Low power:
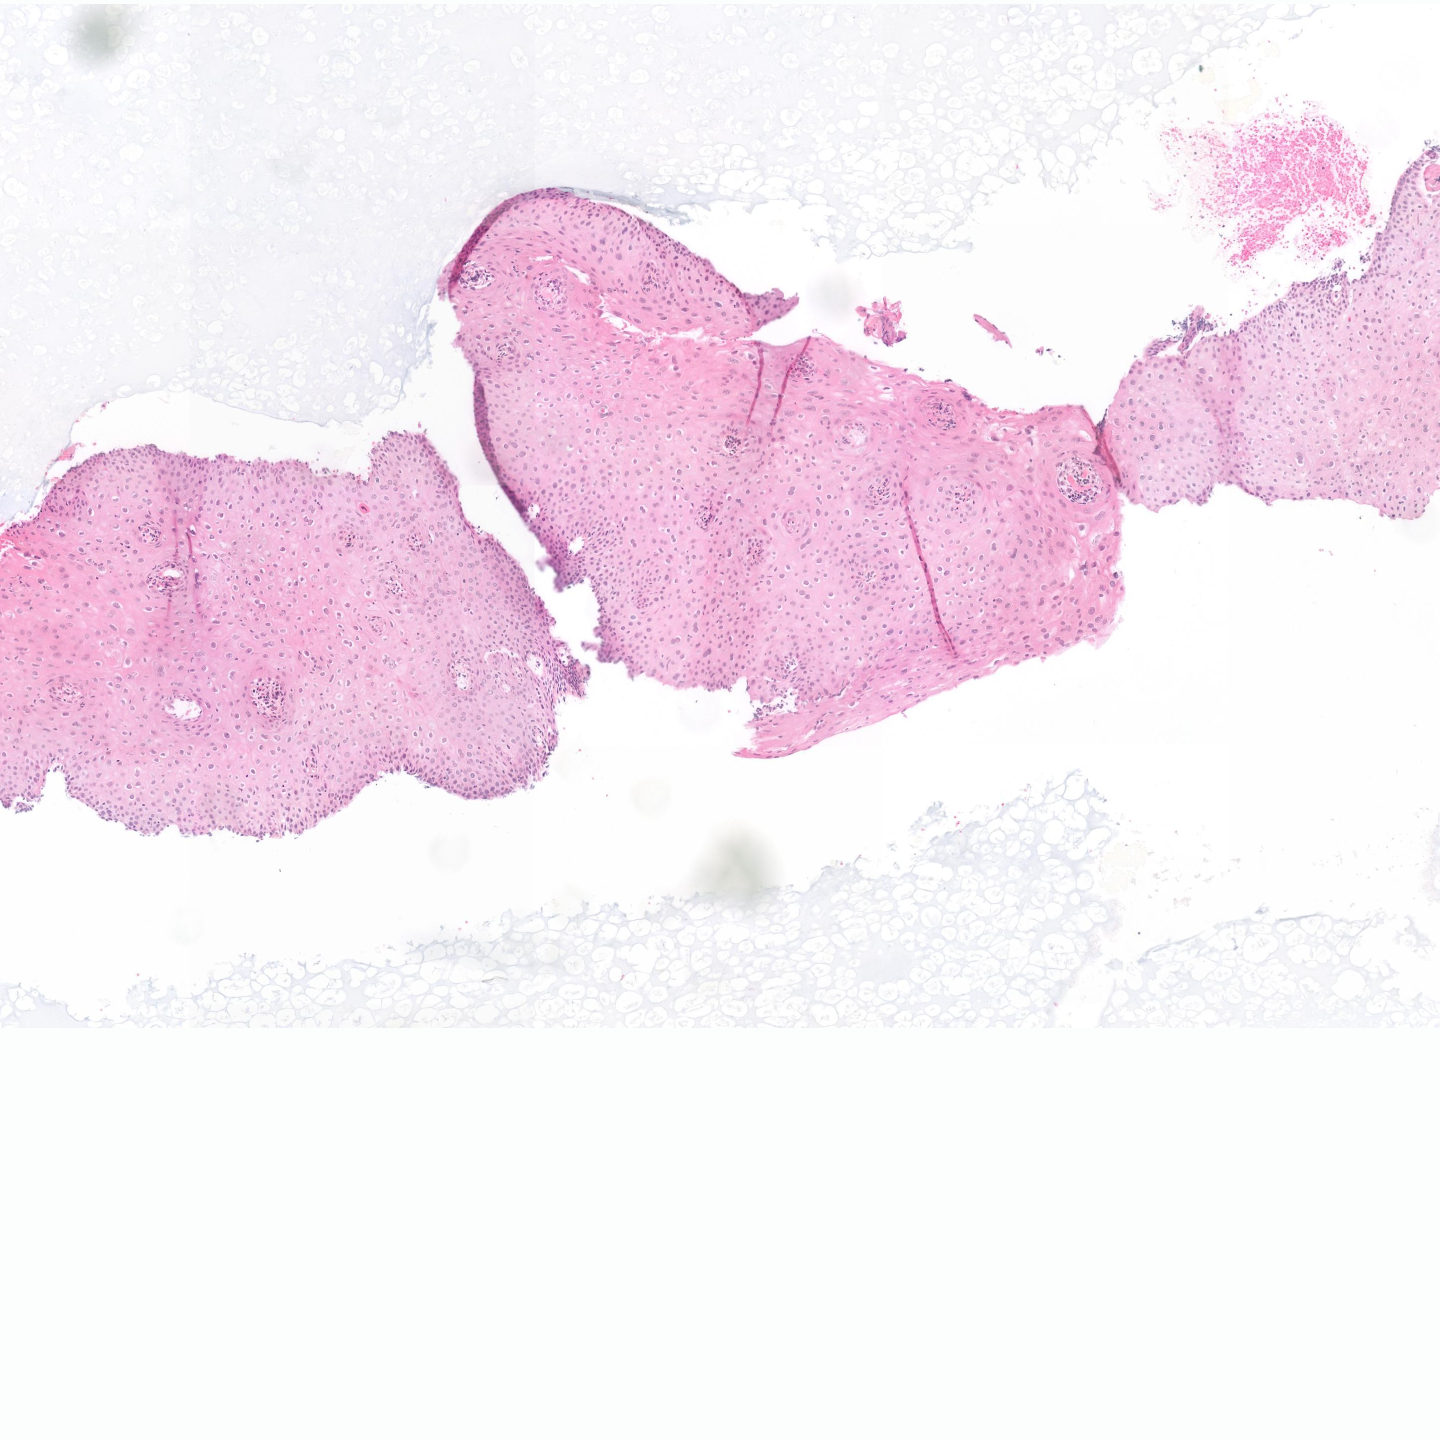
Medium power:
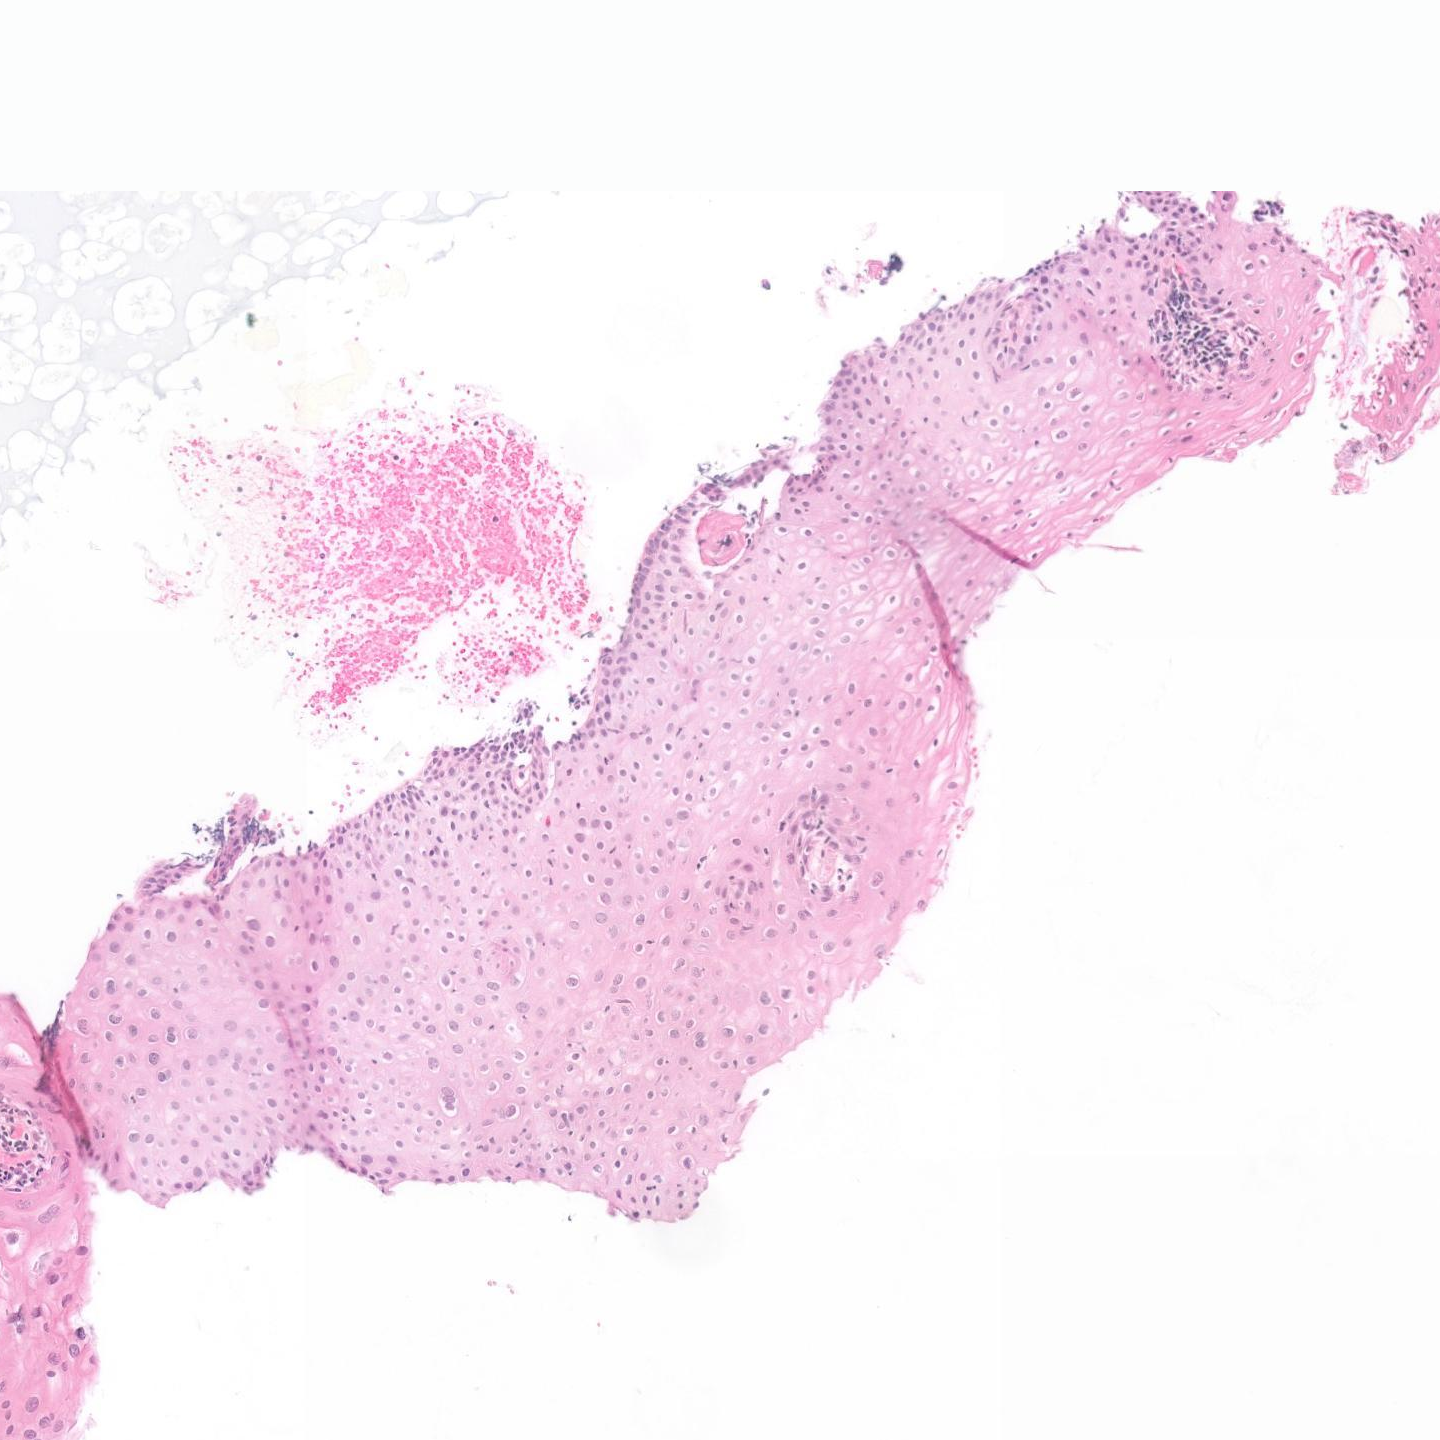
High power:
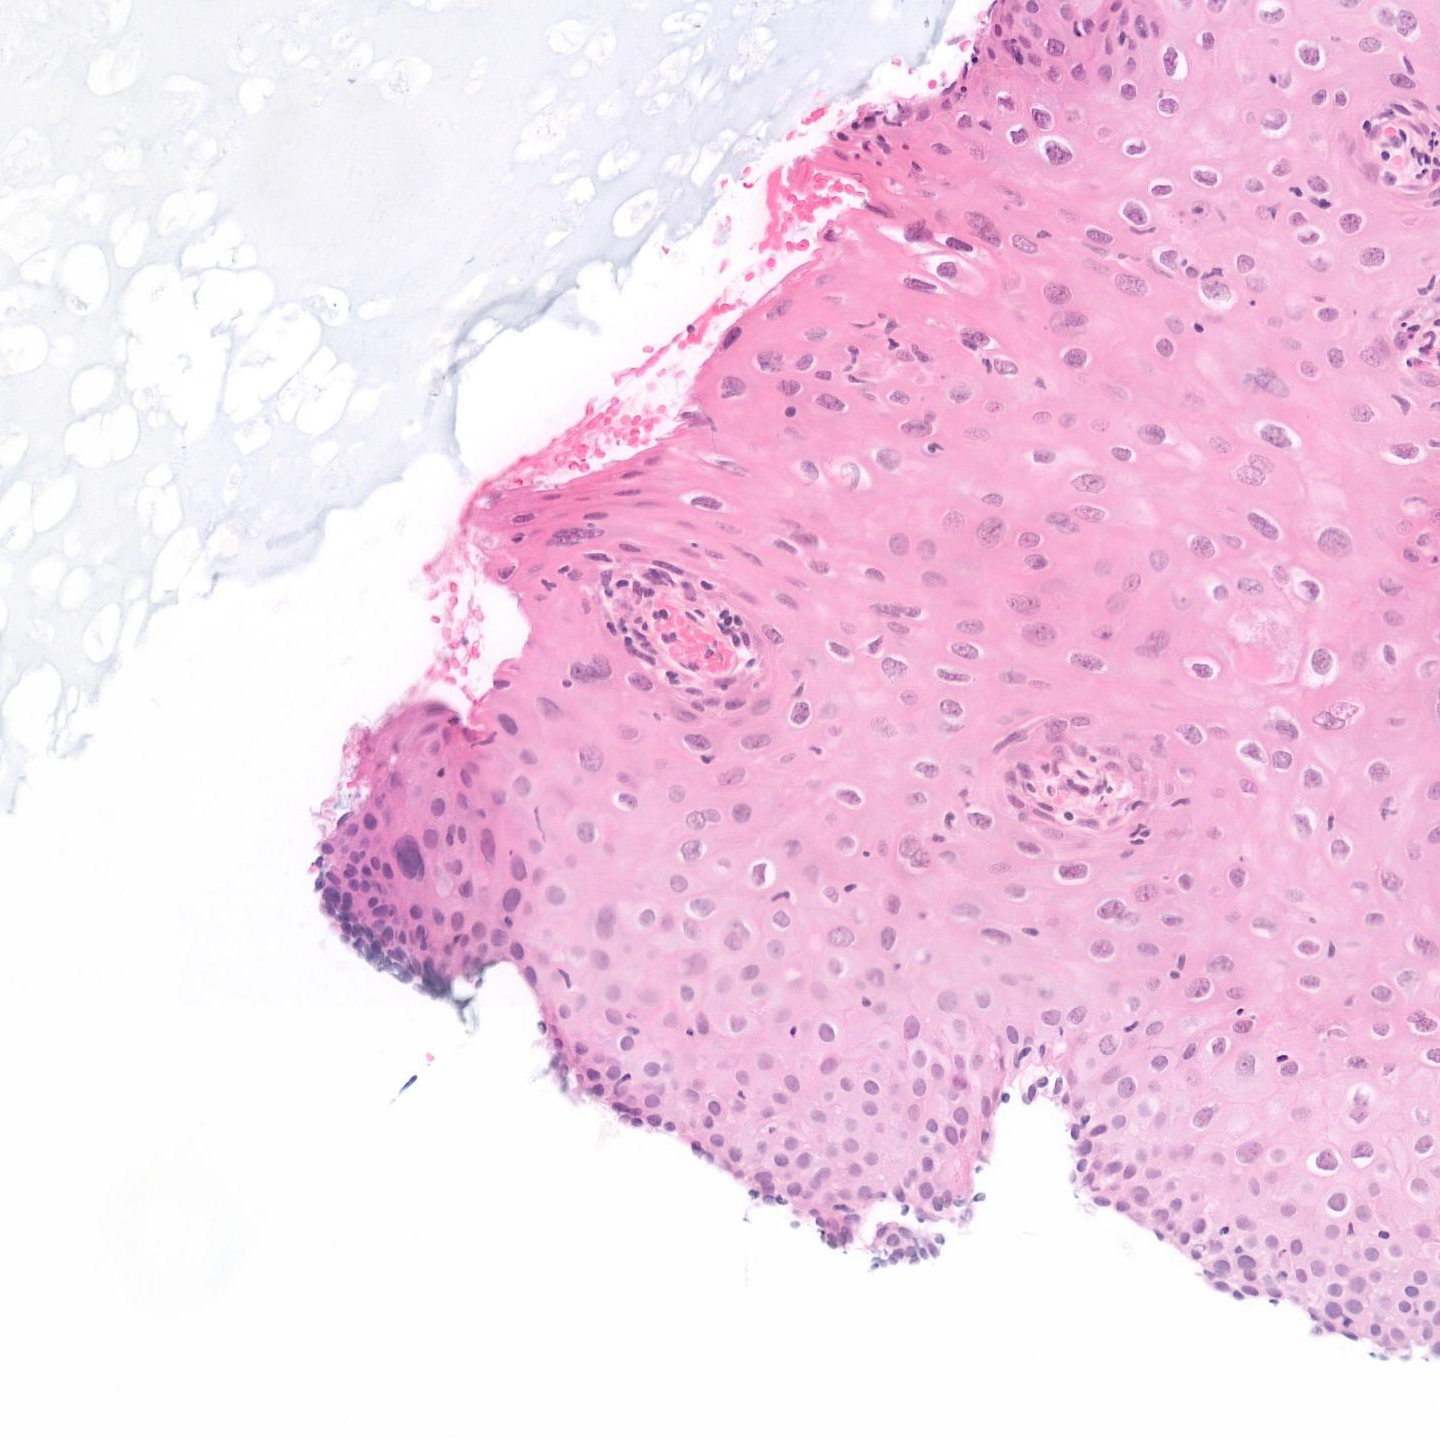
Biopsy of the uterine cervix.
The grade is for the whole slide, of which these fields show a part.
Slide grade: LSIL (low-grade squamous intraepithelial lesion).